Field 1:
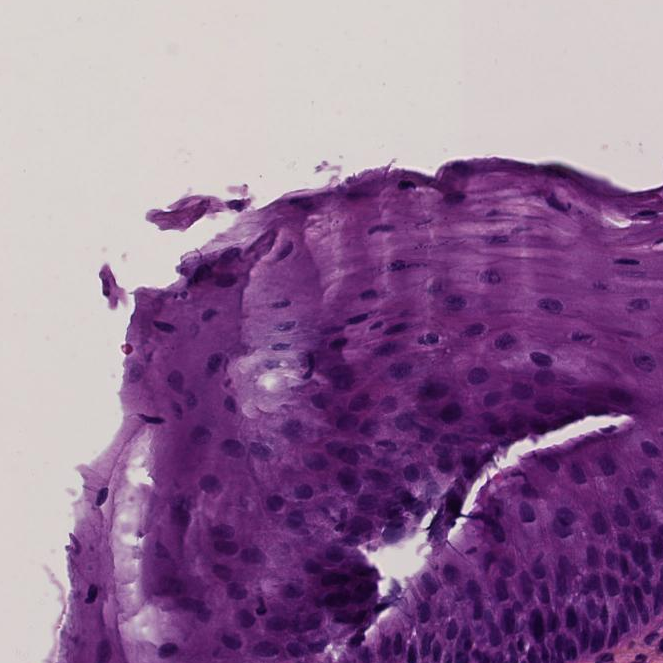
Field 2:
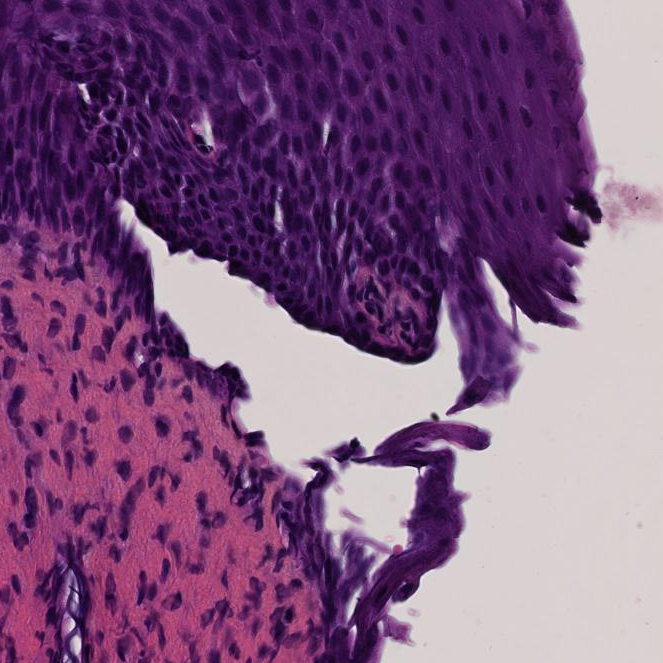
Cervical biopsy.
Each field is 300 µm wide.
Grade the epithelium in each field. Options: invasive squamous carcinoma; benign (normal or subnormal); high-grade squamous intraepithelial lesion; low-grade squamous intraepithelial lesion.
Field 1: benign (normal or subnormal).
Field 2: benign (normal or subnormal).